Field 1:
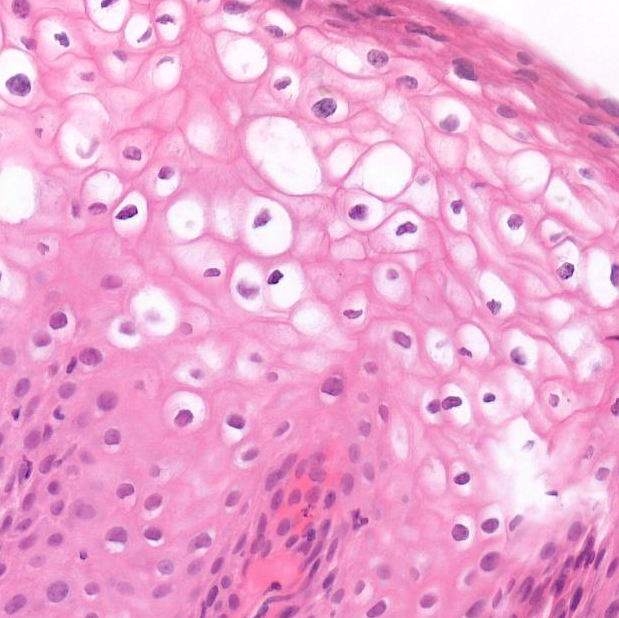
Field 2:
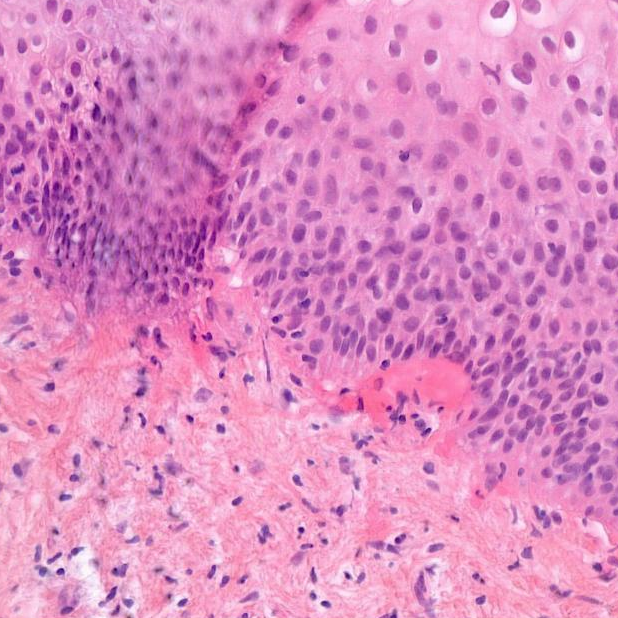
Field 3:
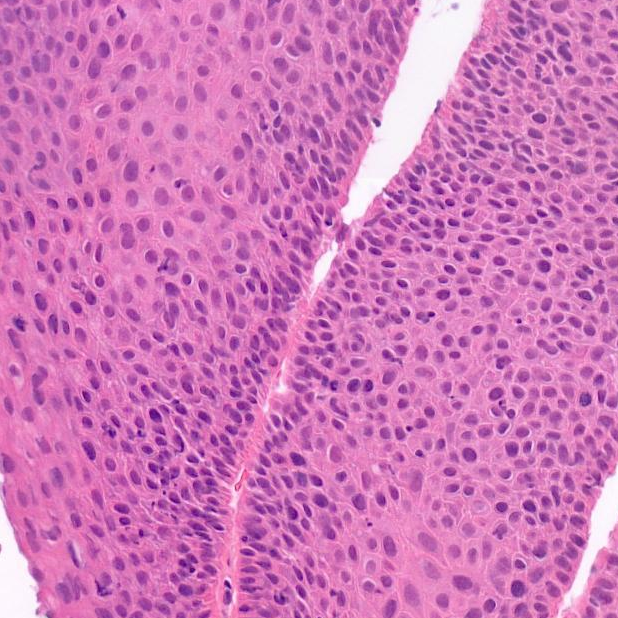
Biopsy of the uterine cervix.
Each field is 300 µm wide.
Field 1: LSIL (low-grade squamous intraepithelial lesion).
Field 2: LSIL (low-grade squamous intraepithelial lesion).
Field 3: LSIL (low-grade squamous intraepithelial lesion).